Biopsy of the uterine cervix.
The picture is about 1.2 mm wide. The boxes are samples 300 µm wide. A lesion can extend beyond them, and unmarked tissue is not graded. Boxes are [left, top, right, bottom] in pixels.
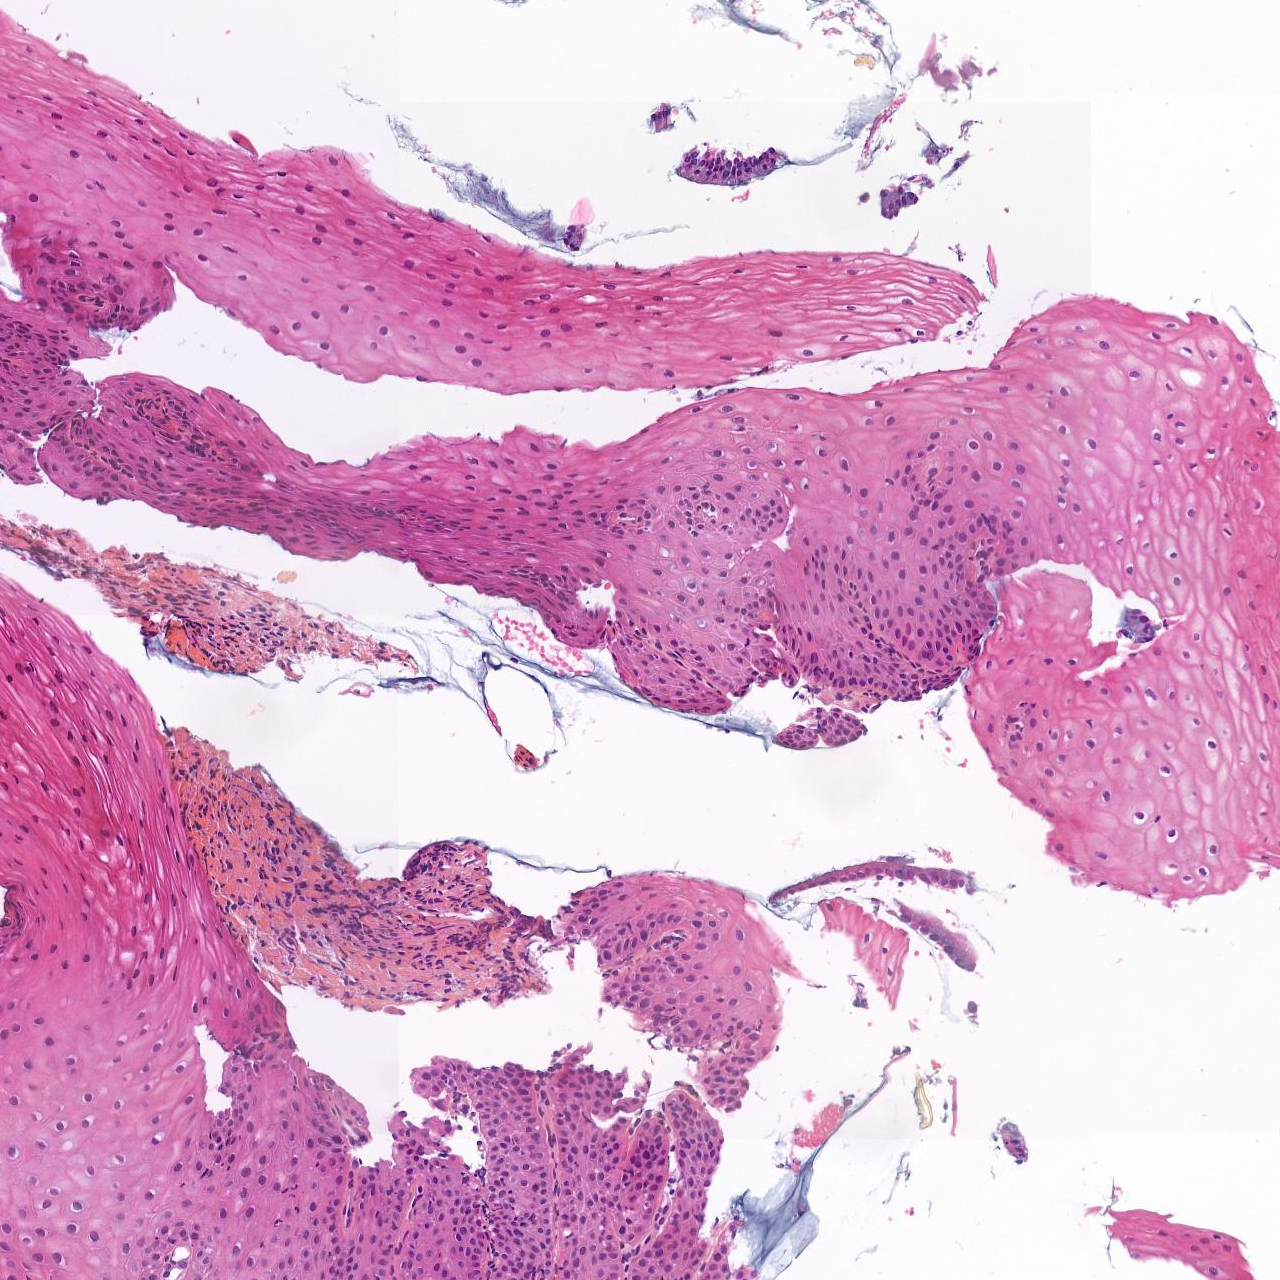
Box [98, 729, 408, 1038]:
Benign.
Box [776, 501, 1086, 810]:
Benign.